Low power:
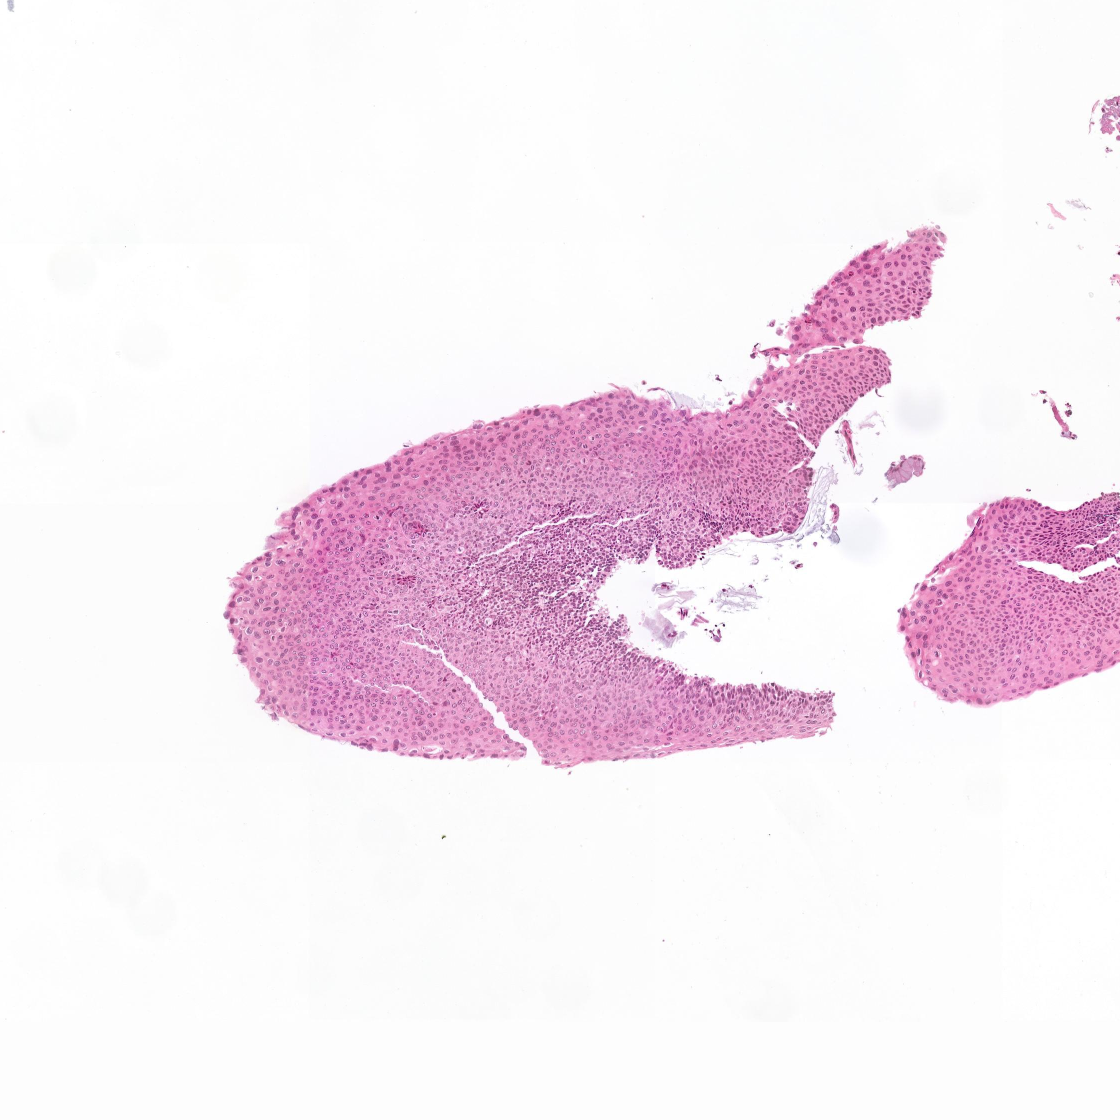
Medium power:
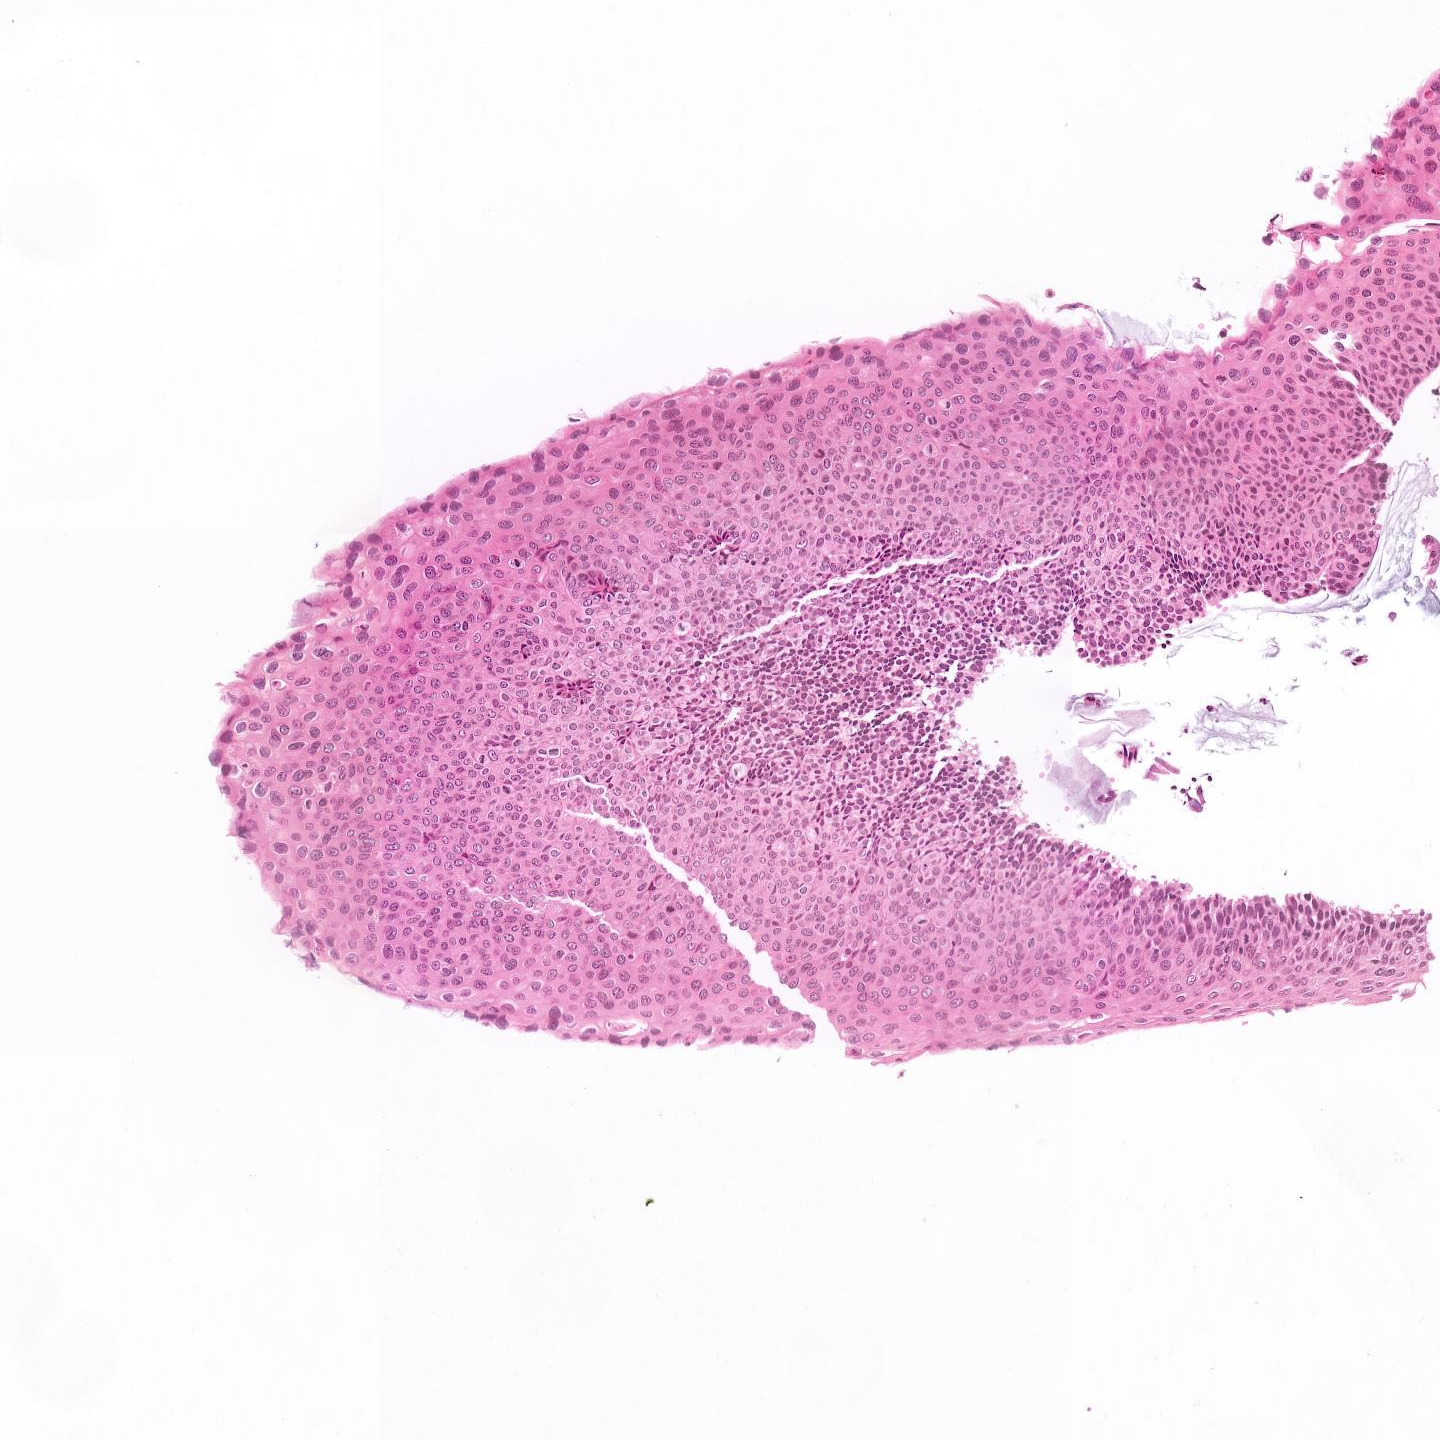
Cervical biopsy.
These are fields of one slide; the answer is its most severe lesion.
Slide grade: high-grade squamous intraepithelial lesion.